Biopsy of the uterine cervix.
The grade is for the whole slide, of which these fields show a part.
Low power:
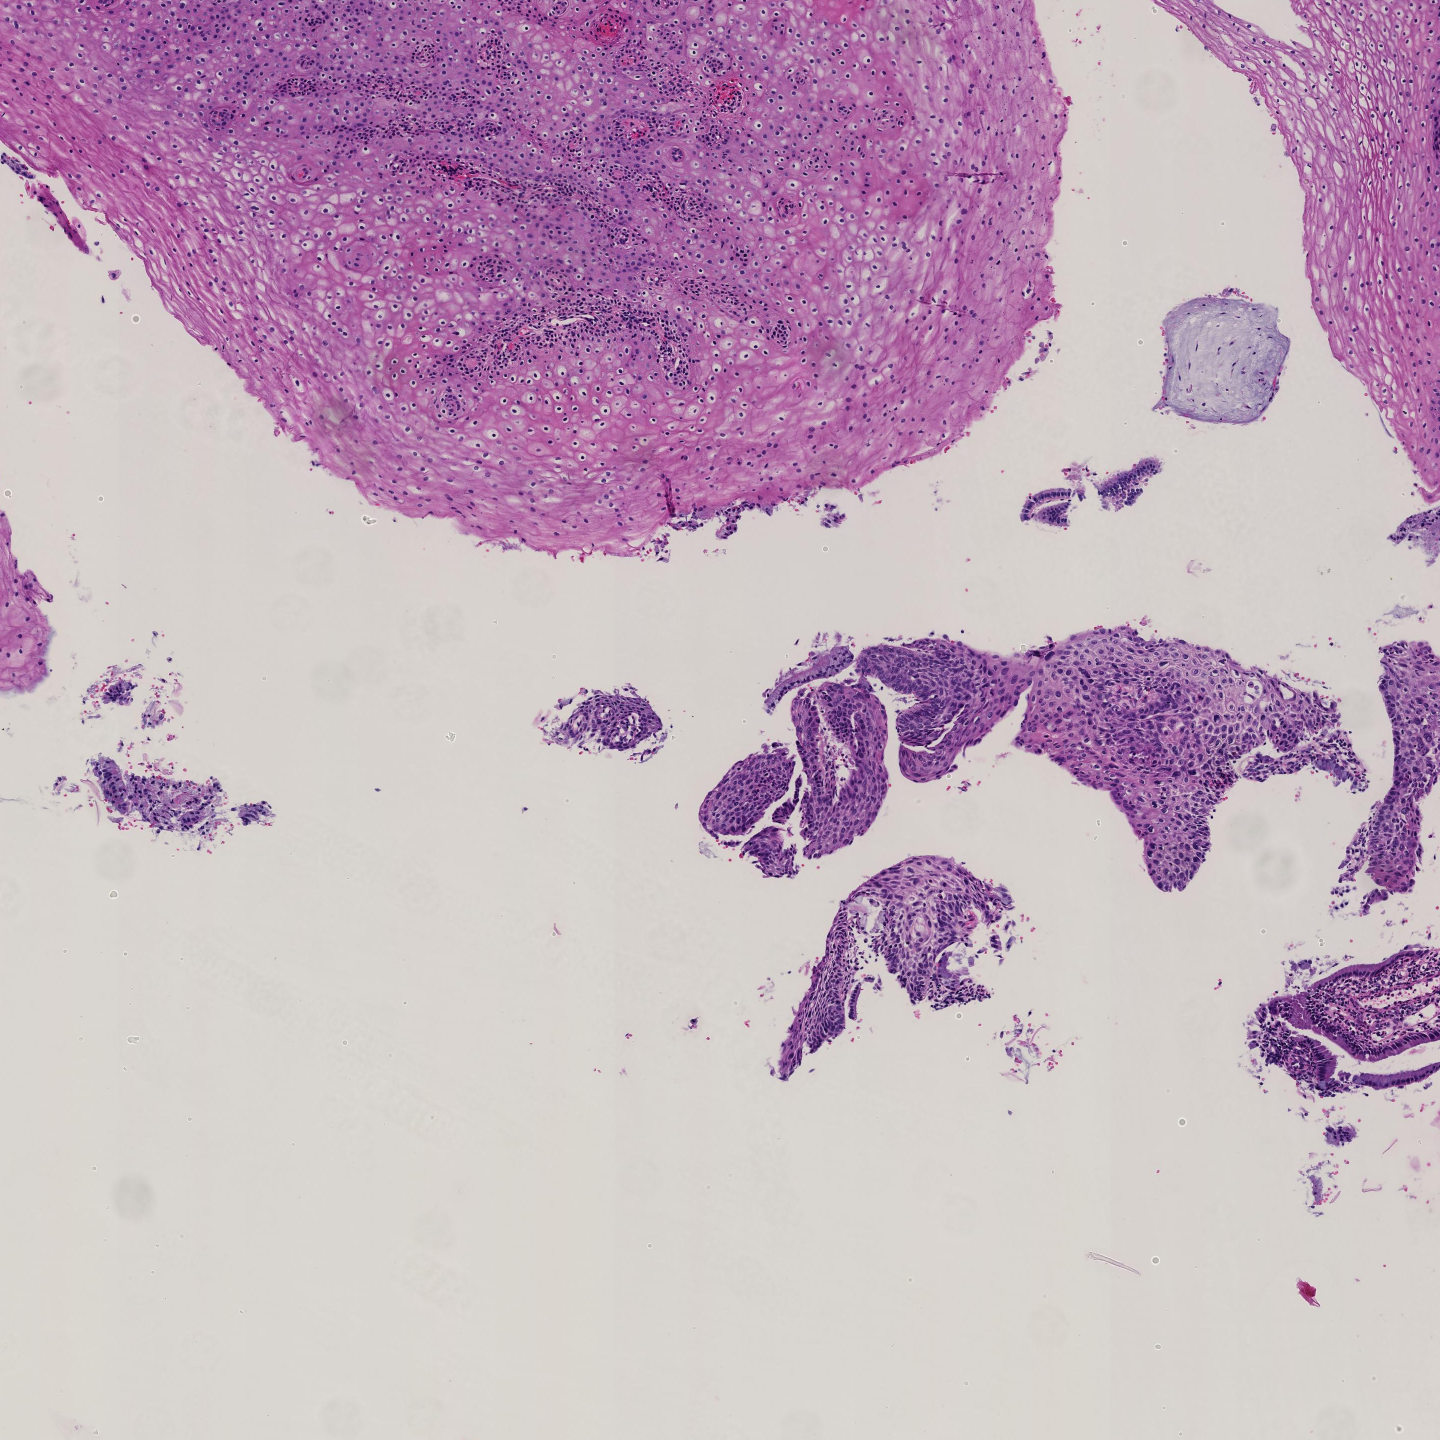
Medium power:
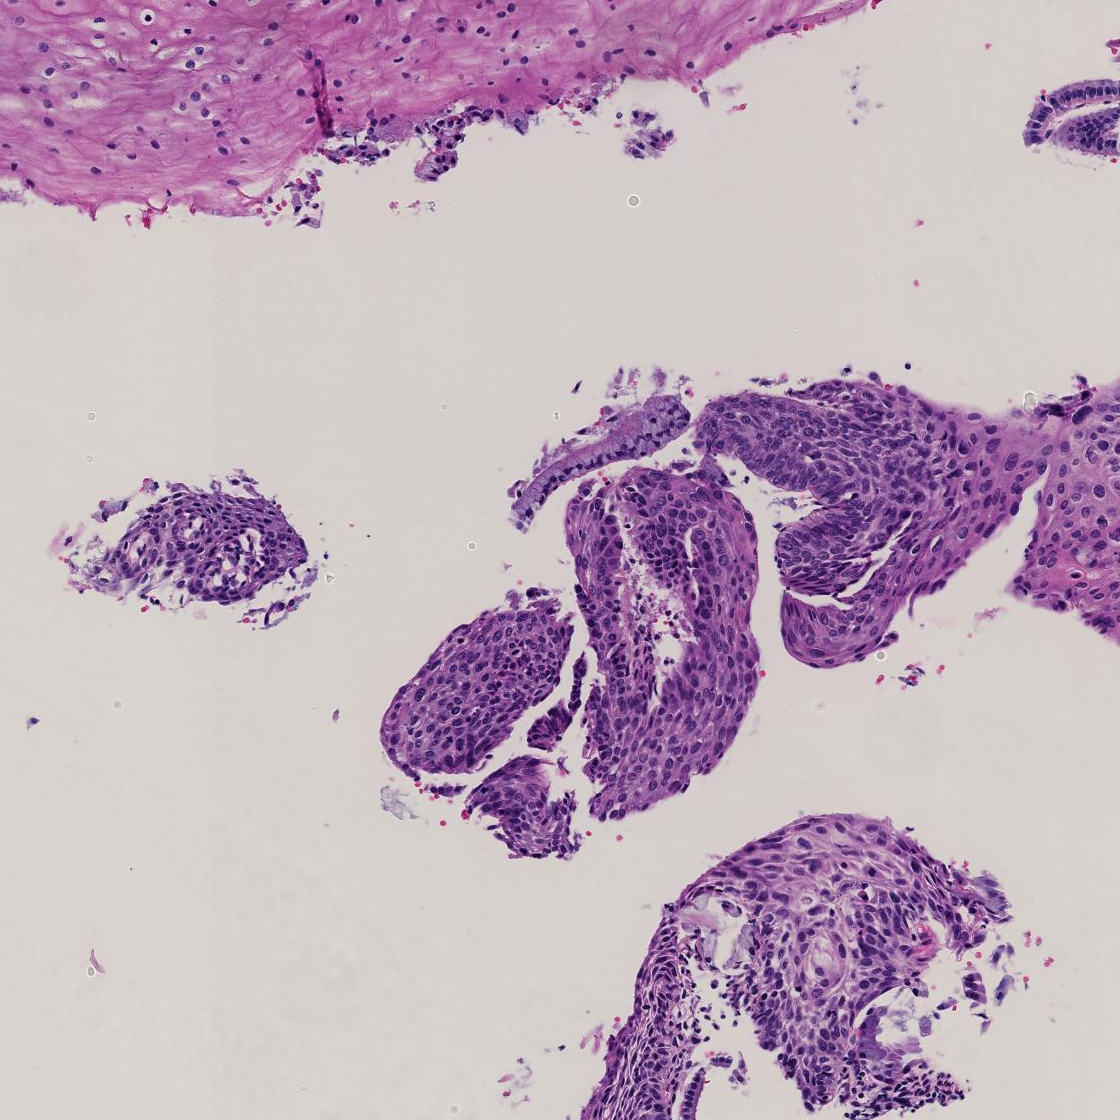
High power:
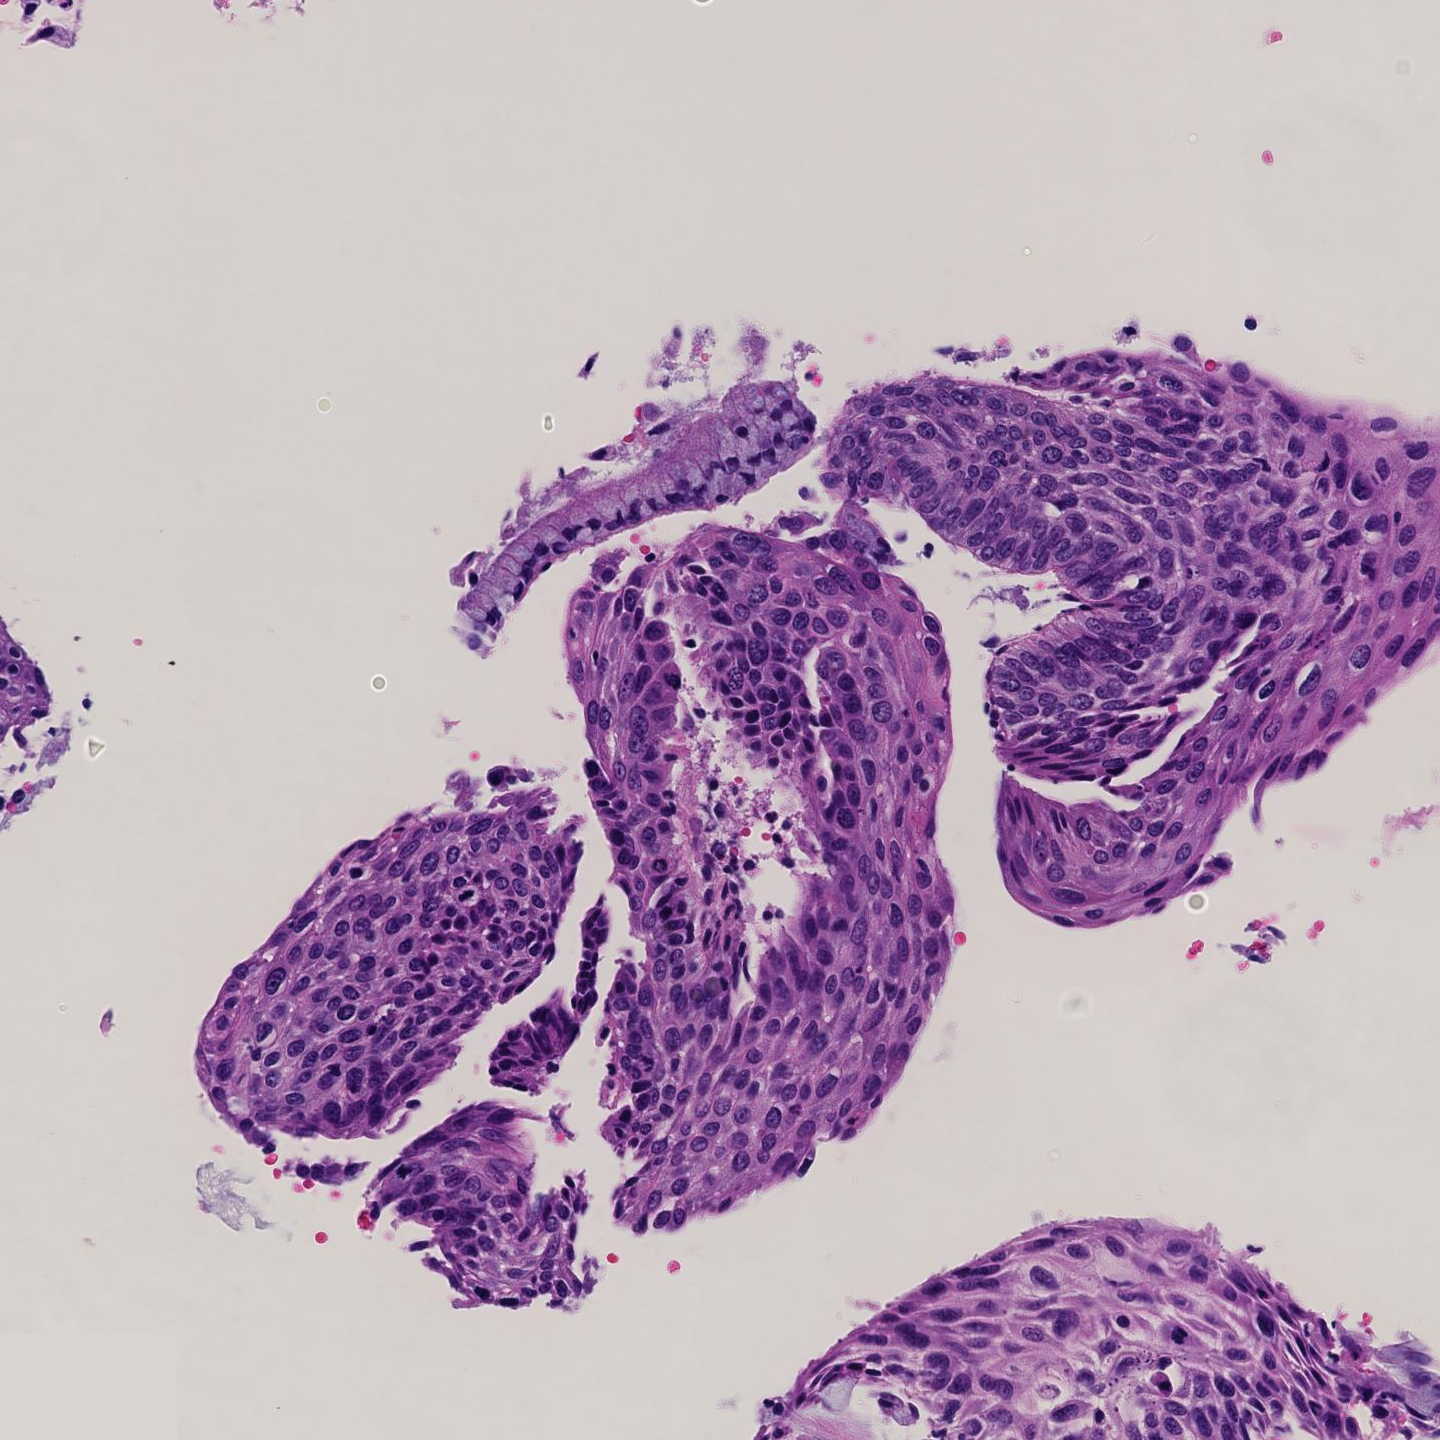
Most severe finding on the slide: high-grade squamous intraepithelial lesion.